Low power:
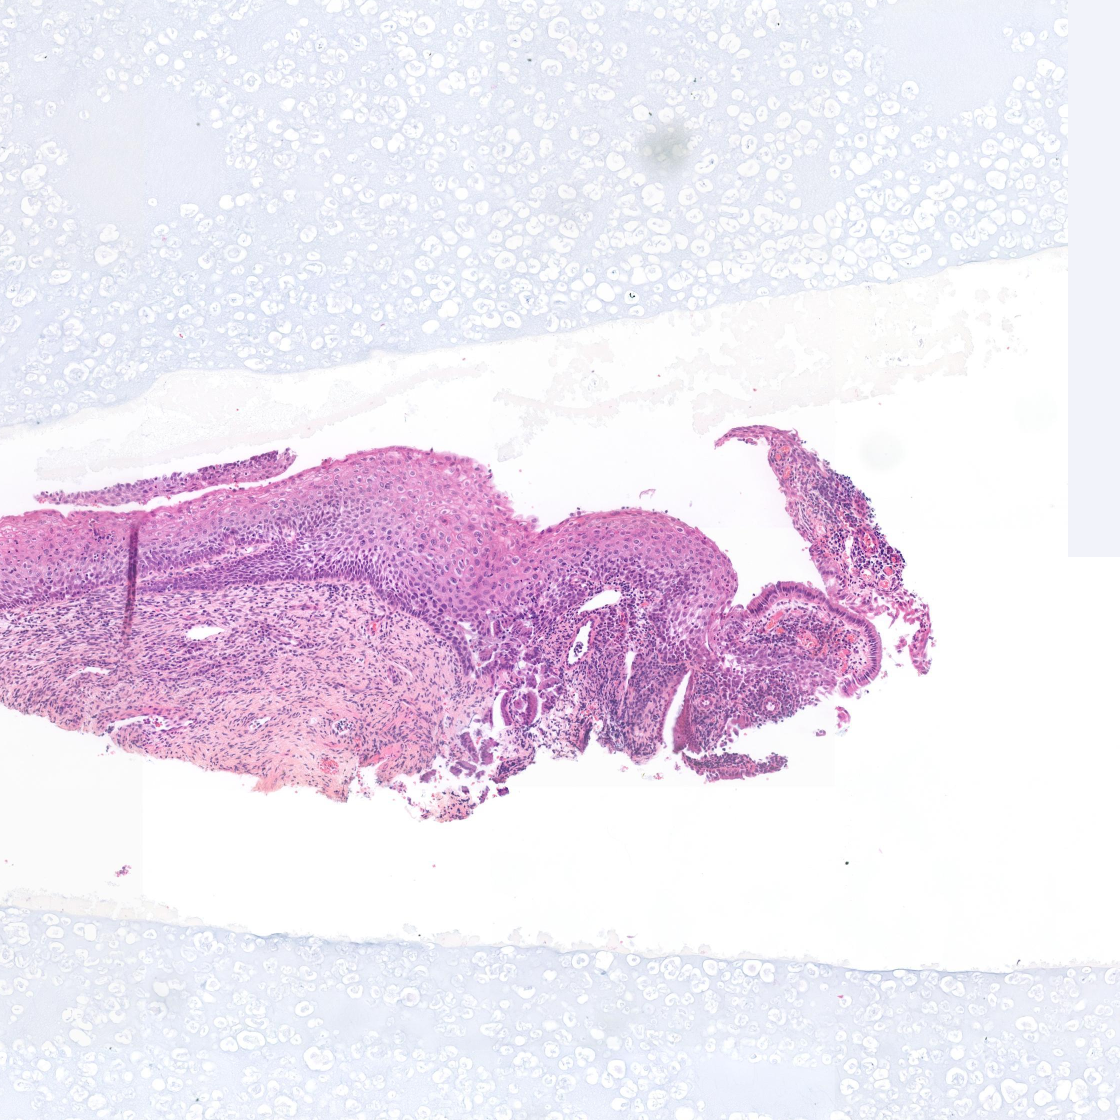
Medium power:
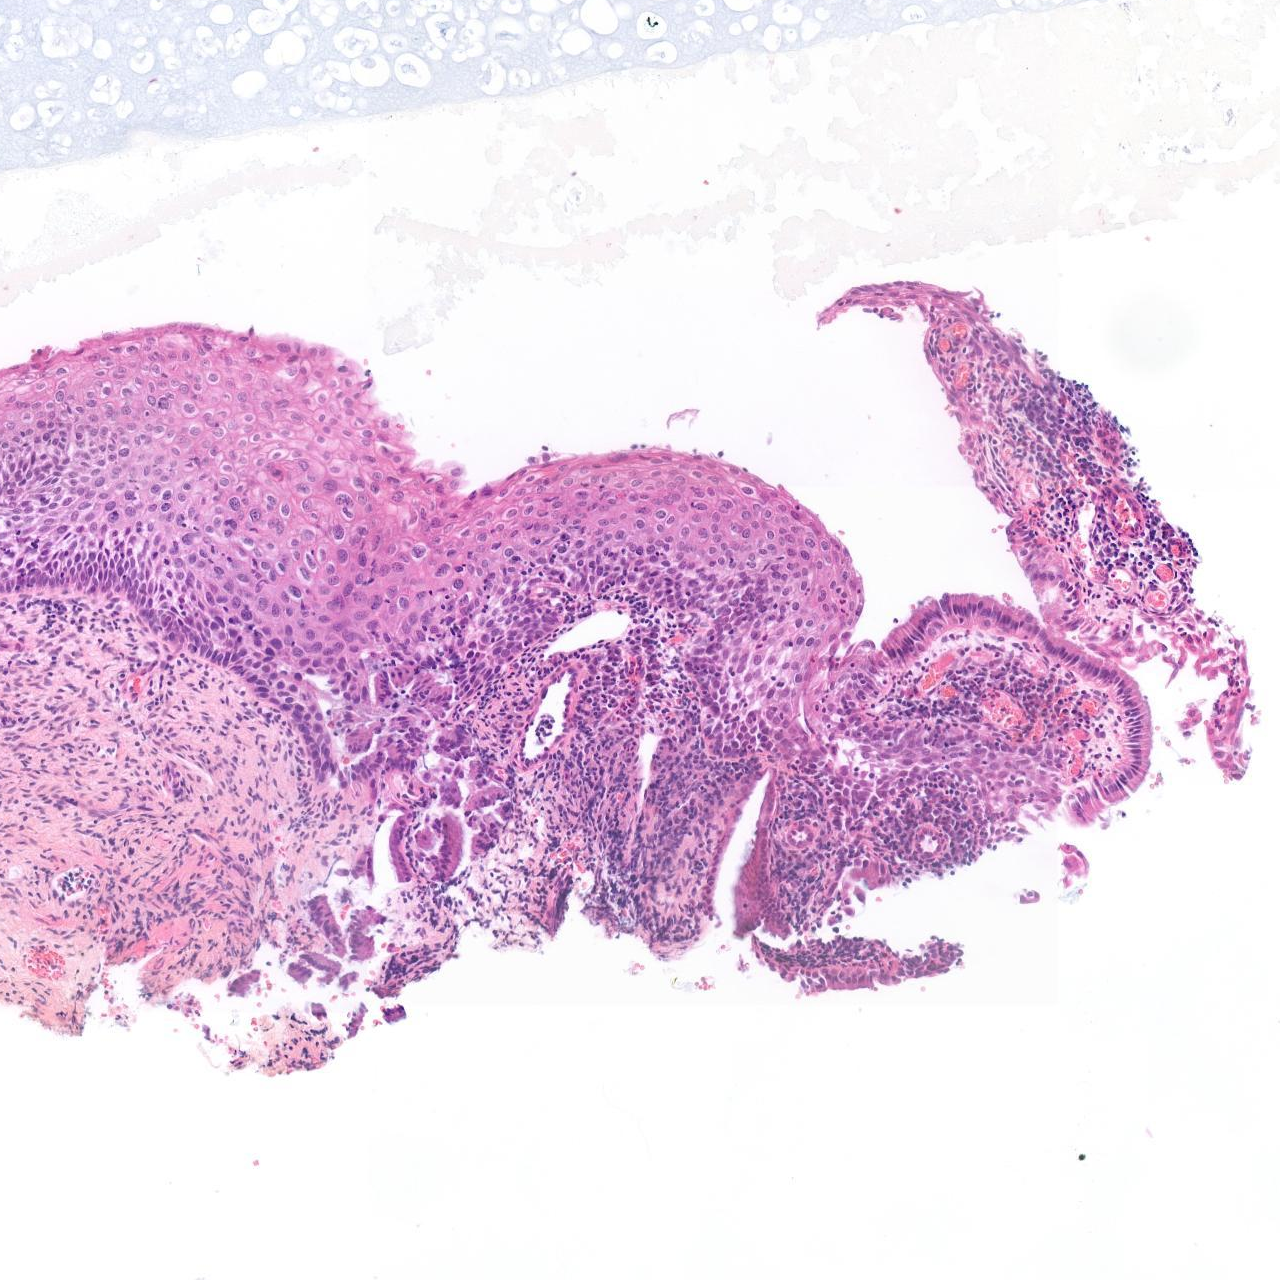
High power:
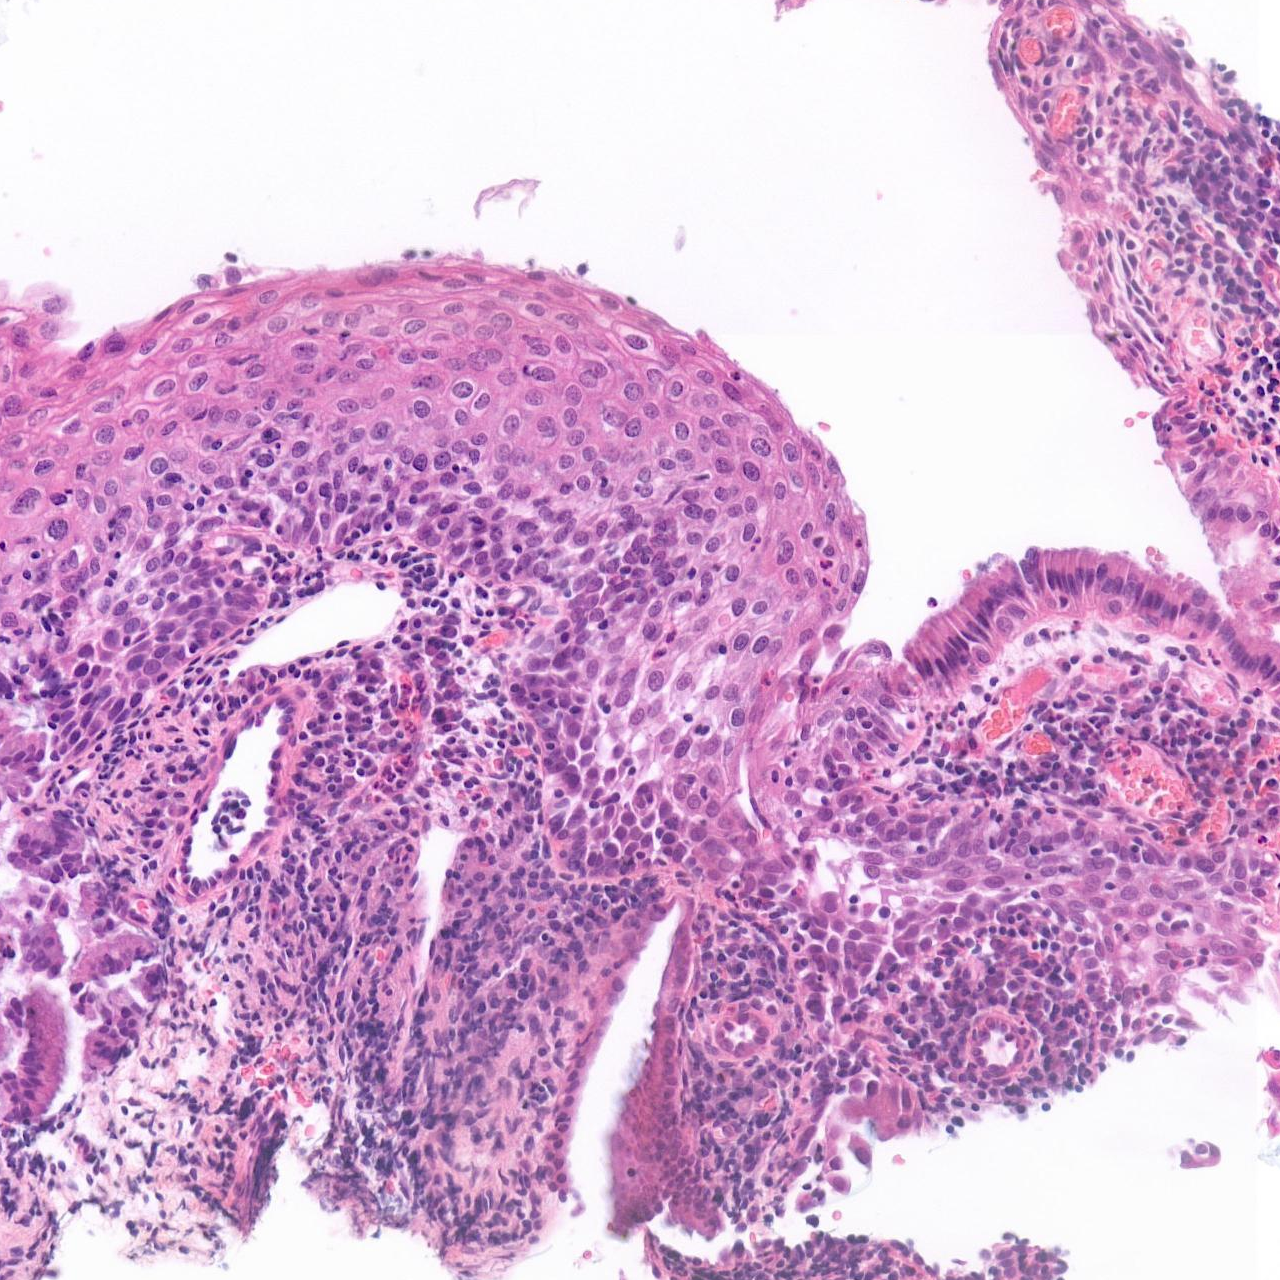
Biopsy of the uterine cervix.
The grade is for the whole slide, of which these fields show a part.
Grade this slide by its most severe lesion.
Most severe finding on the slide: HSIL (high-grade squamous intraepithelial lesion).